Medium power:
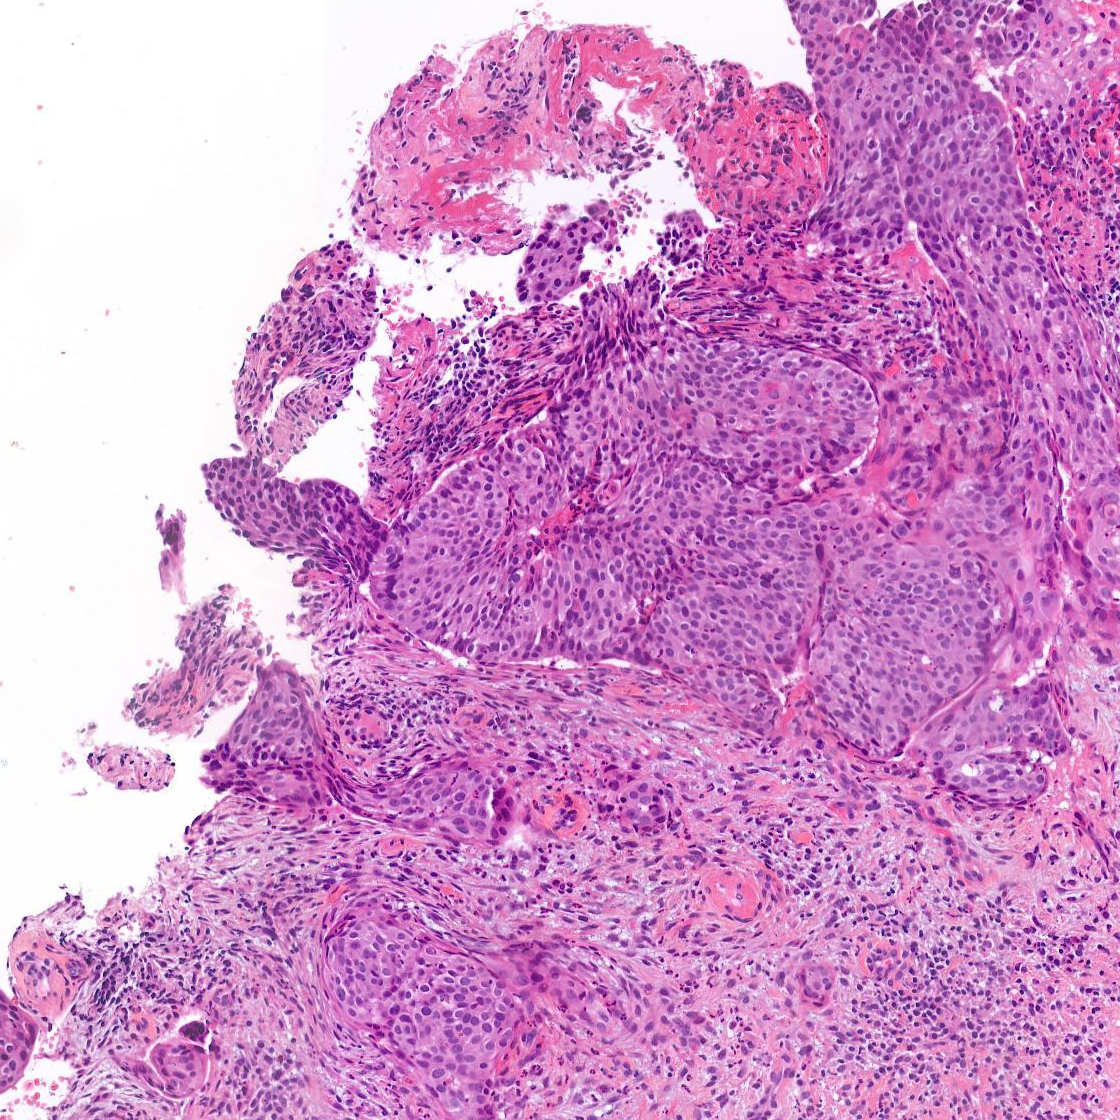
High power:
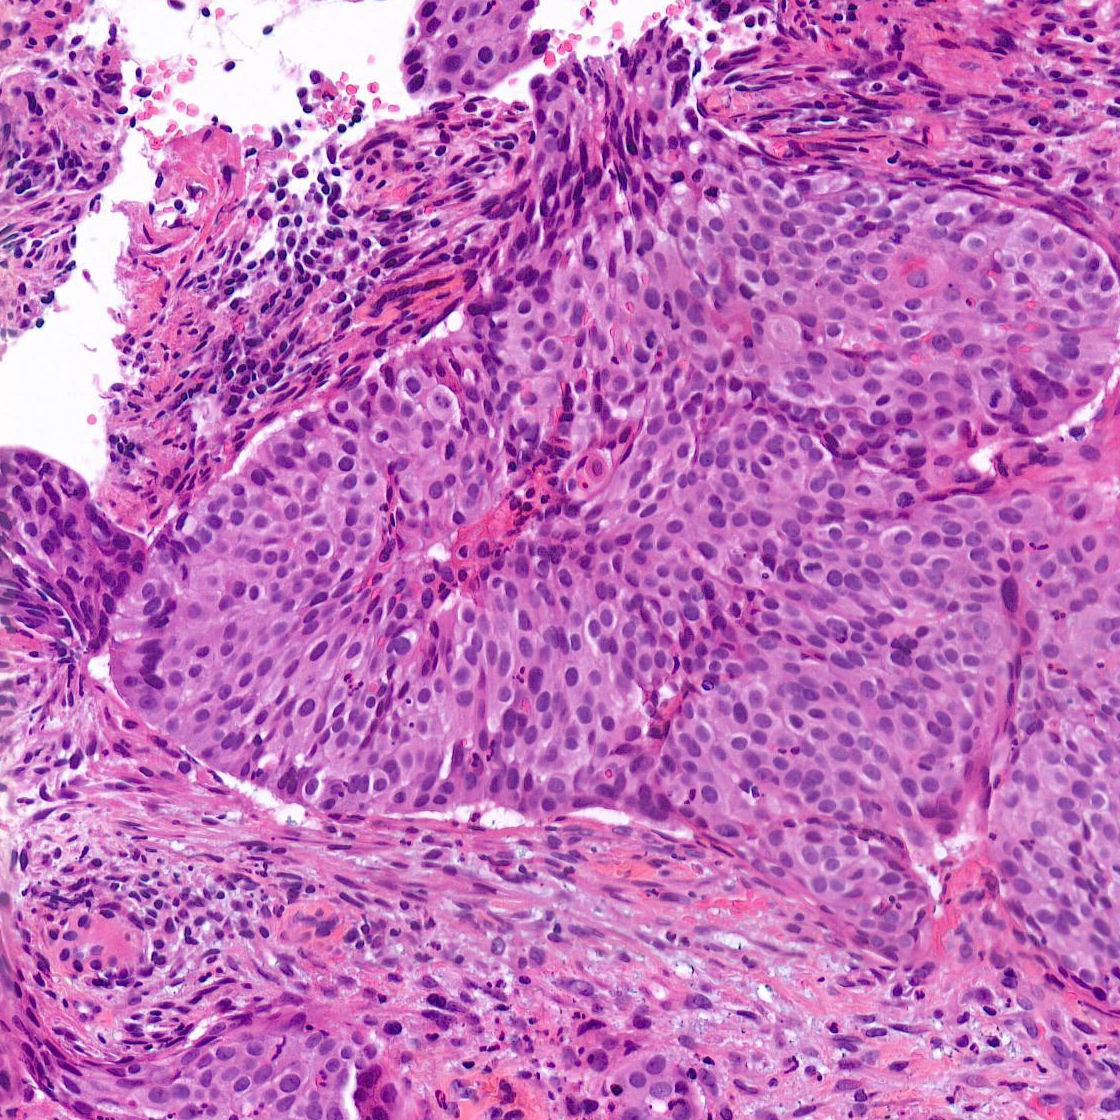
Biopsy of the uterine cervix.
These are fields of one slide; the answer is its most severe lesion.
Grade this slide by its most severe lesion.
Invasive squamous carcinoma.